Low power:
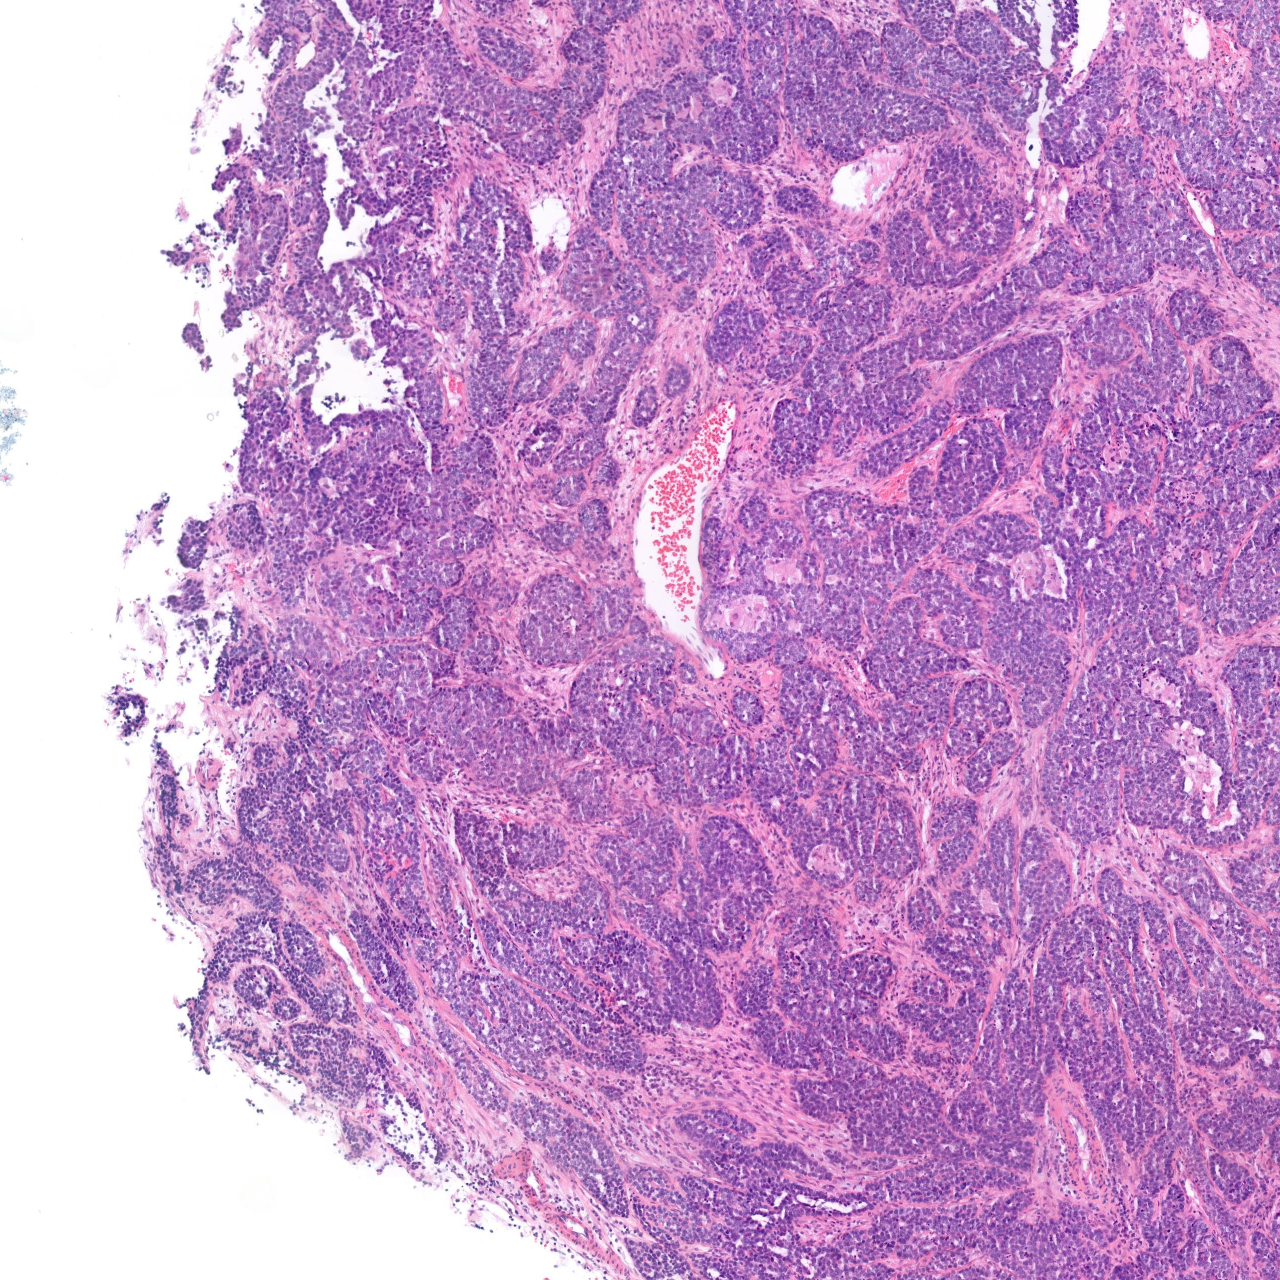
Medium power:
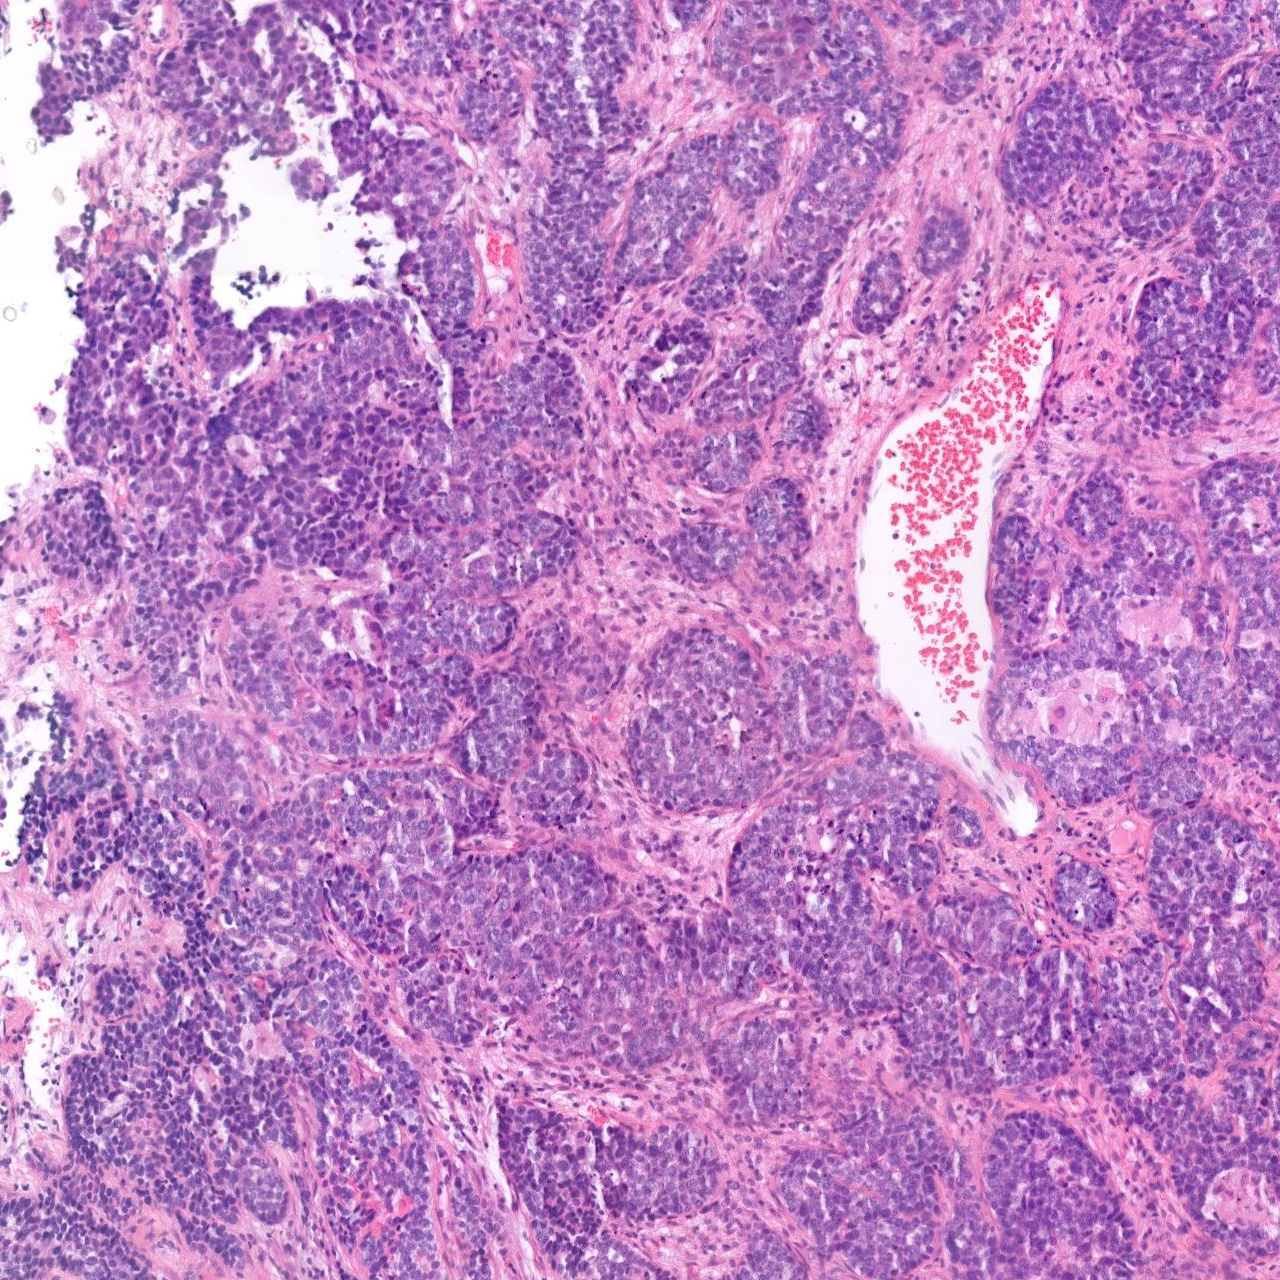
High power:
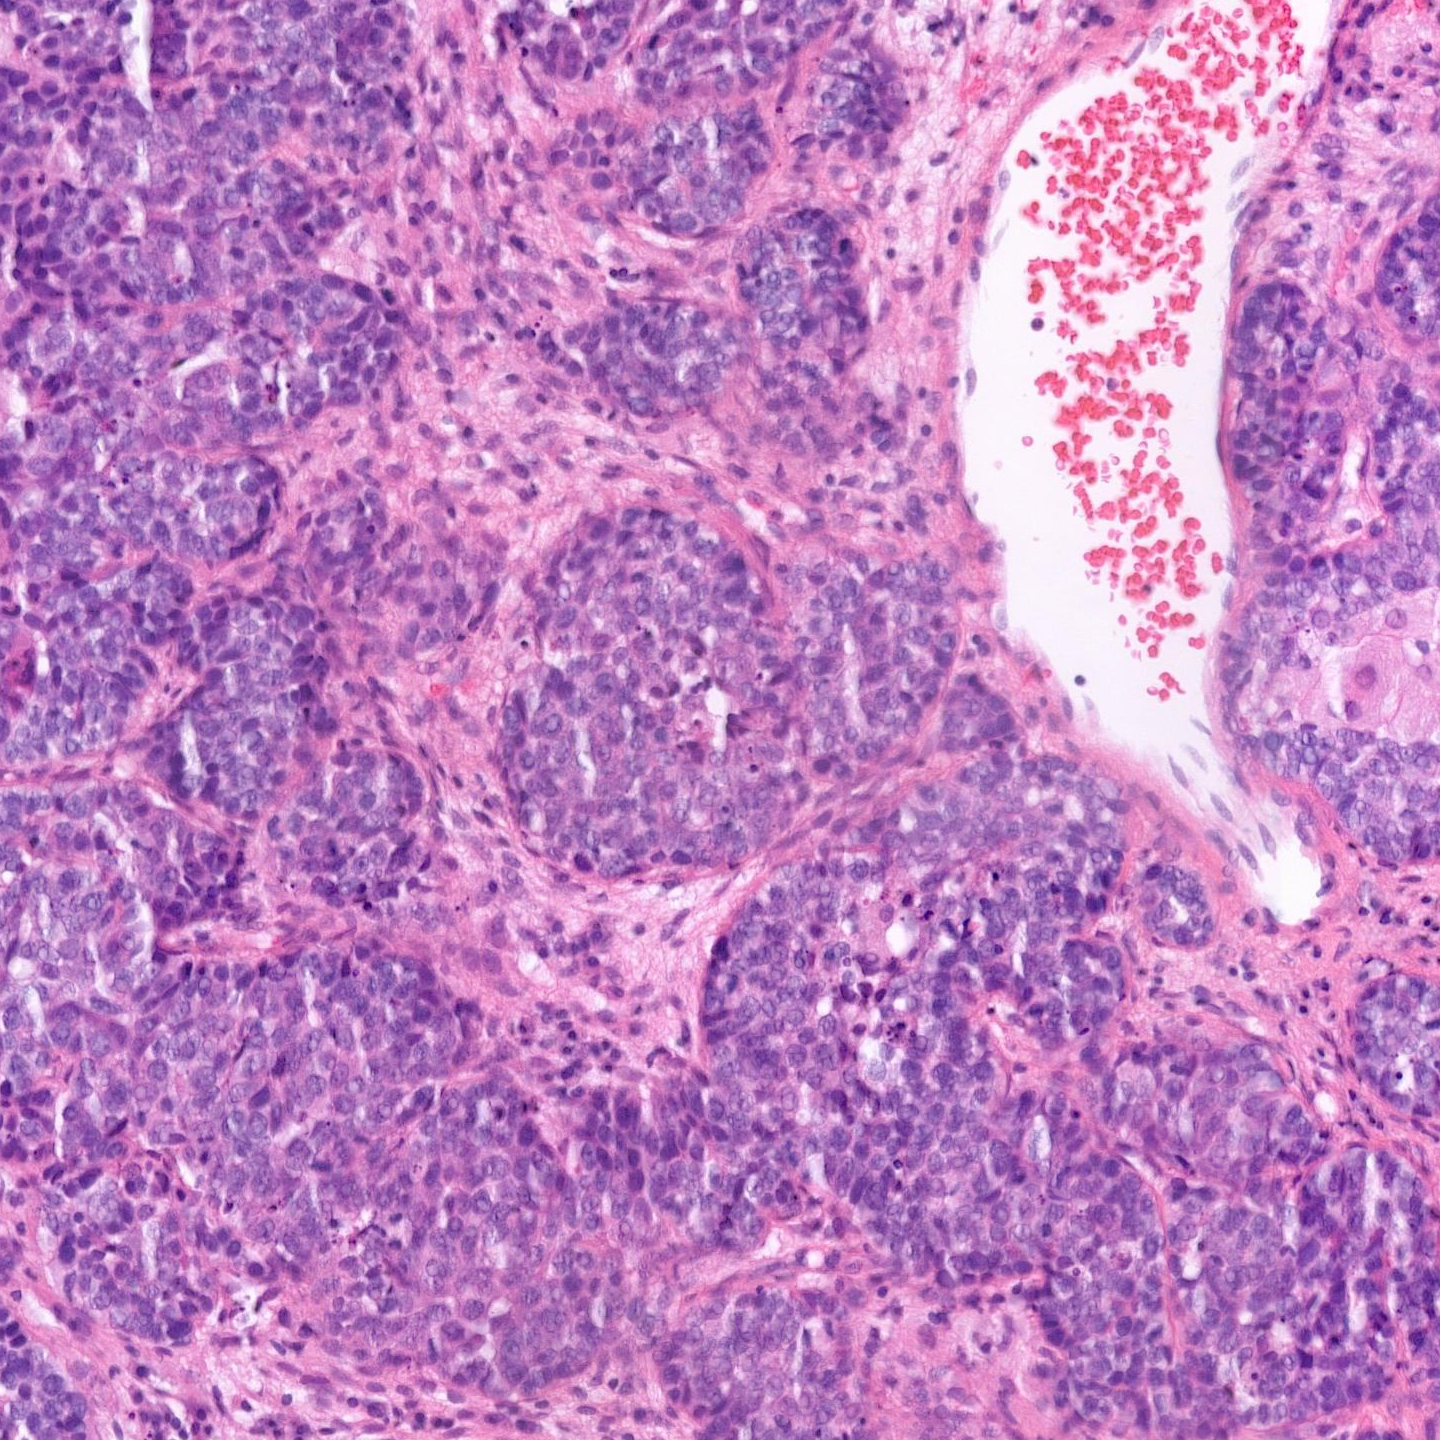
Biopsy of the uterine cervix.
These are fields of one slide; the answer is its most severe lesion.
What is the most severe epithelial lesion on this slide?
Invasive cancer (squamous carcinoma).